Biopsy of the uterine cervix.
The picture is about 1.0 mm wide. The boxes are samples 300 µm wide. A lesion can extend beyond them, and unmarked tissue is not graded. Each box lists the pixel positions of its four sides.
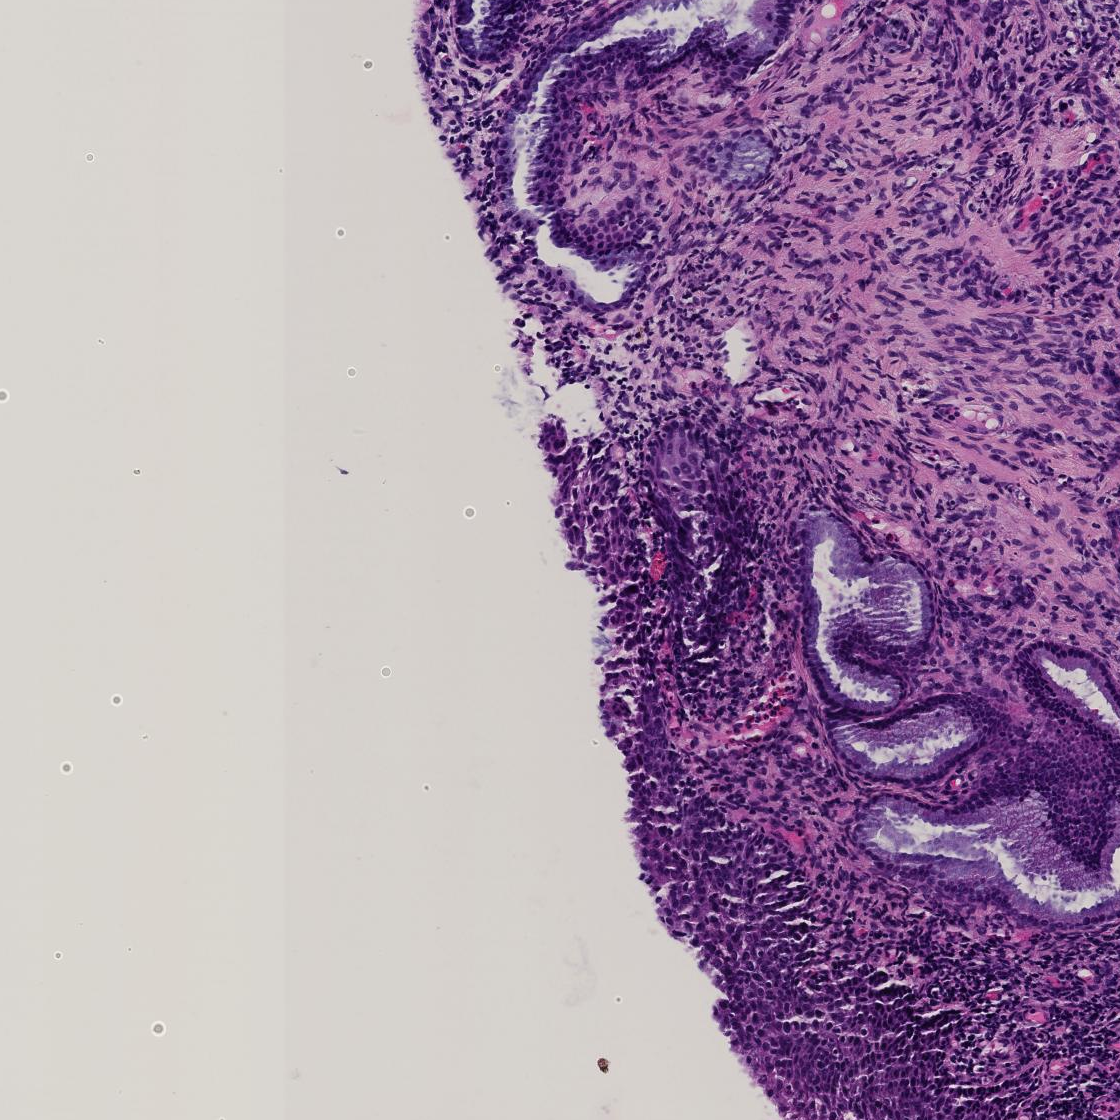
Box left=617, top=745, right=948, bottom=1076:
HSIL (high-grade squamous intraepithelial lesion).